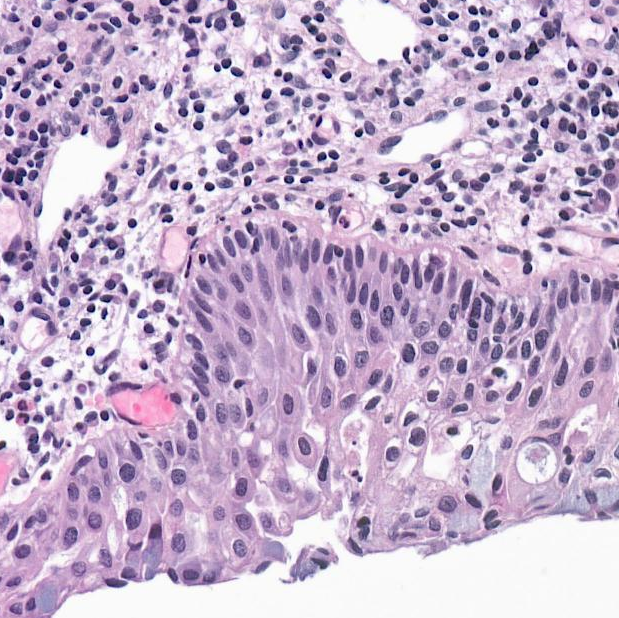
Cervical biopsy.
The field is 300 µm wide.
Benign (normal or subnormal).